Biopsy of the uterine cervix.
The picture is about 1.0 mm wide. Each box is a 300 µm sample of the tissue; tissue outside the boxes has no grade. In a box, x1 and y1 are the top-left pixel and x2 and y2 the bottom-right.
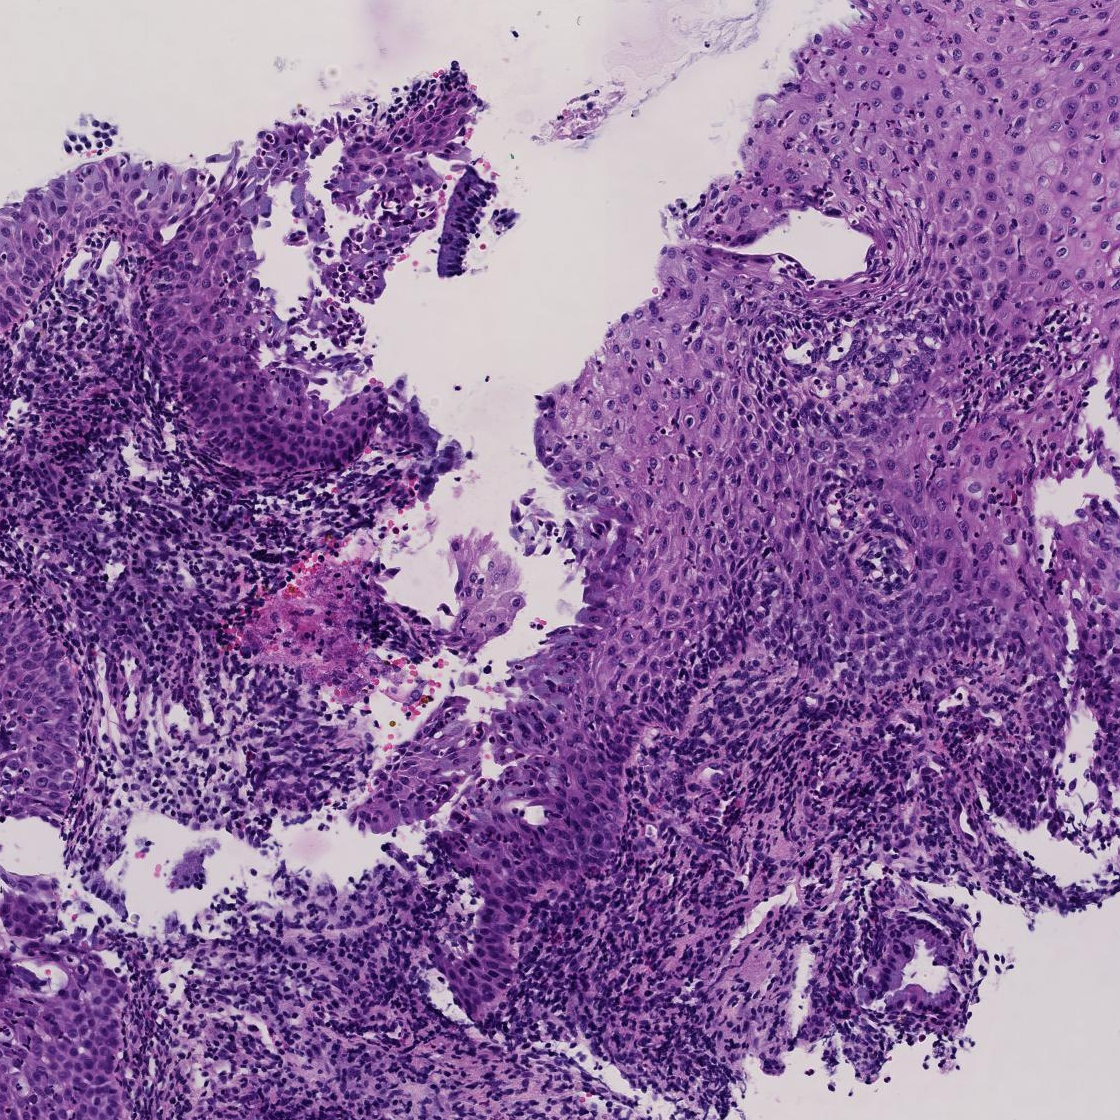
Benign: x1=556 y1=497 x2=888 y2=829